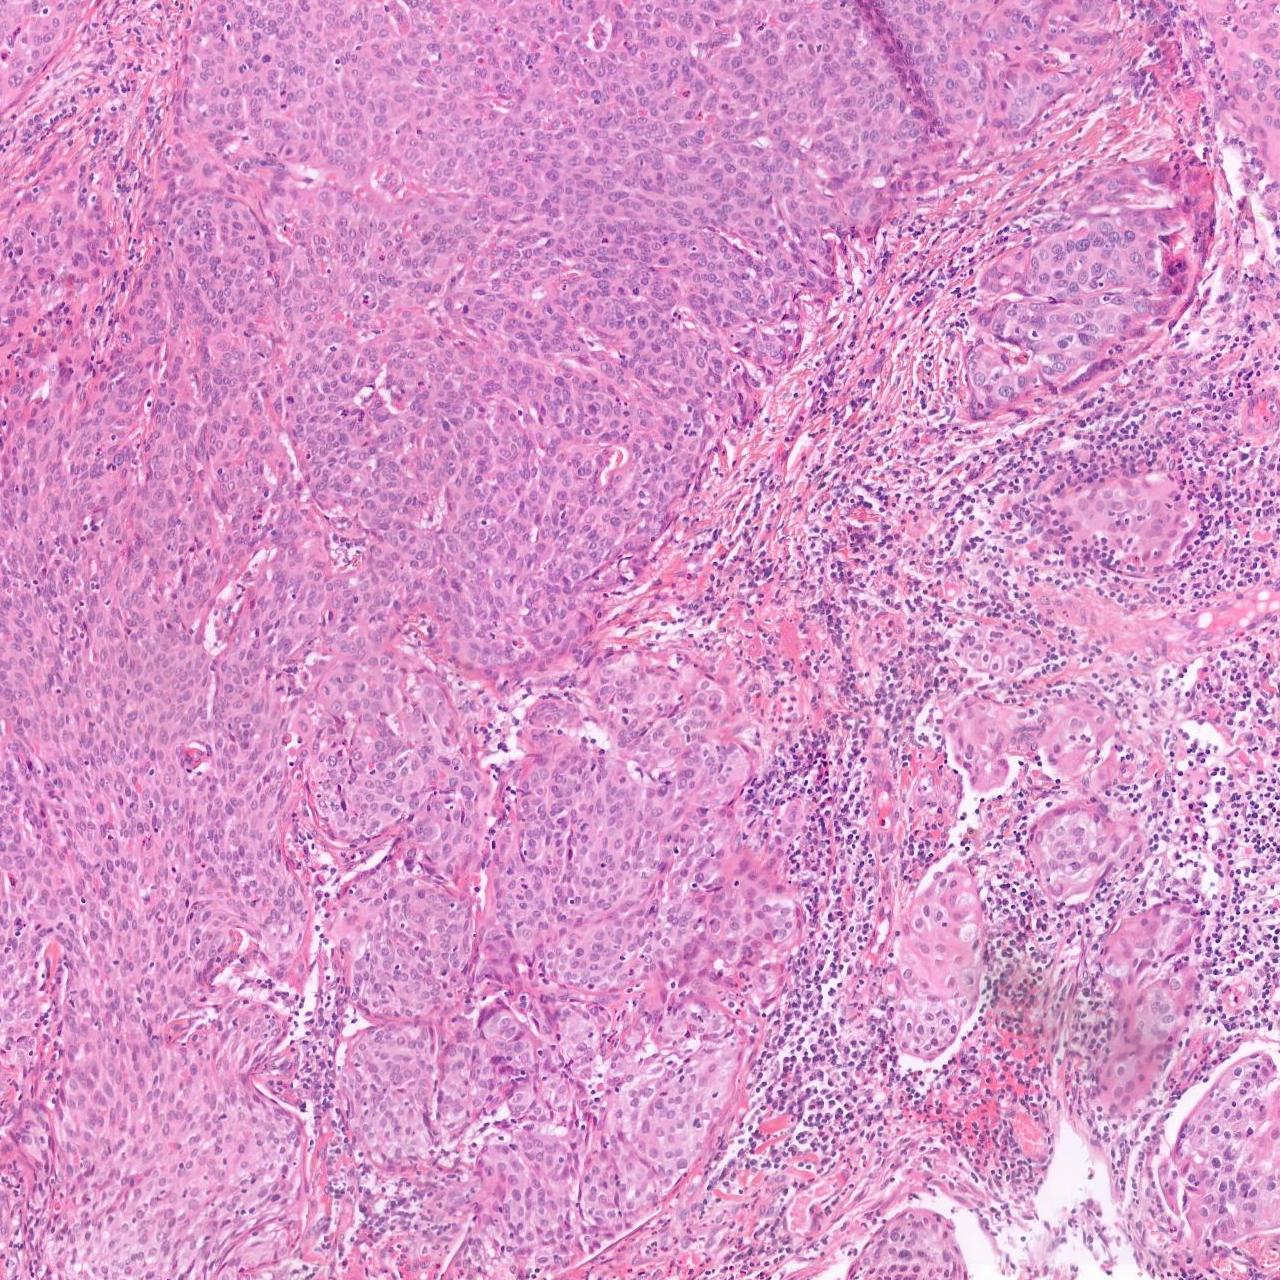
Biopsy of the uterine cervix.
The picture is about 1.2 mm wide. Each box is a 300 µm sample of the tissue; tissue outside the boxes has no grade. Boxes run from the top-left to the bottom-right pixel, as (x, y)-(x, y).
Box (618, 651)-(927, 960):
Invasive cancer (squamous carcinoma).